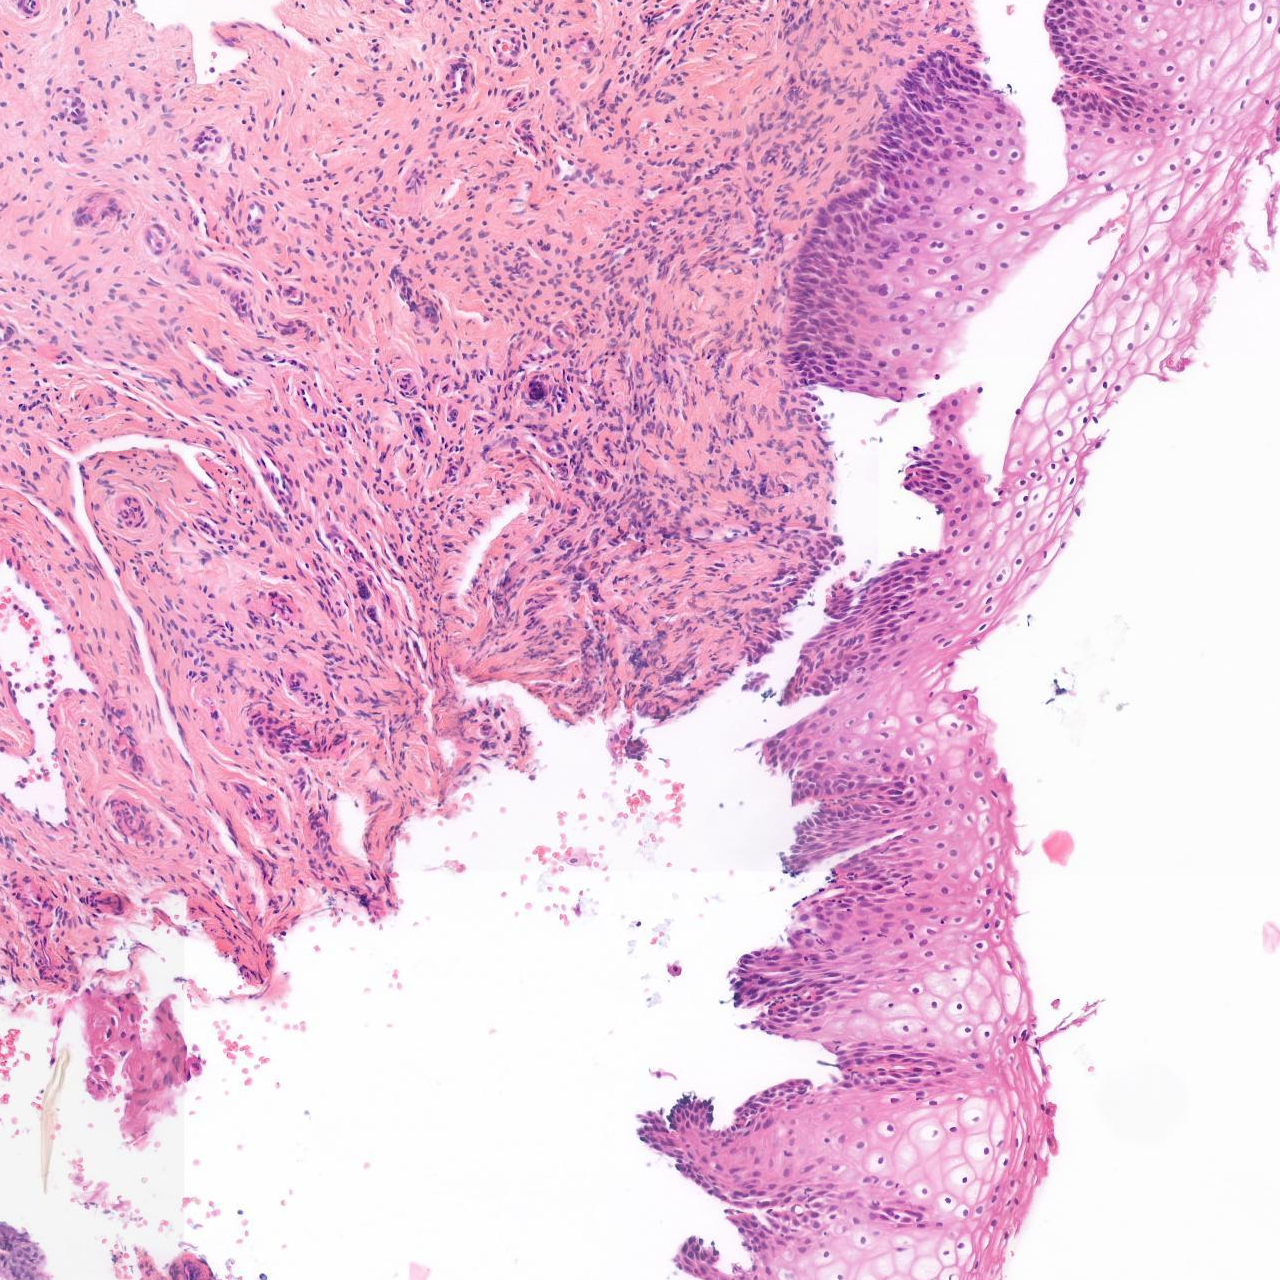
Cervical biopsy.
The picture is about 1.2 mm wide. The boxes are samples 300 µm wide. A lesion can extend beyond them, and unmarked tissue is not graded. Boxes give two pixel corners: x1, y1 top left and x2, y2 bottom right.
LSIL (low-grade squamous intraepithelial lesion): x1=703 y1=67 x2=1012 y2=376; x1=624 y1=679 x2=934 y2=988